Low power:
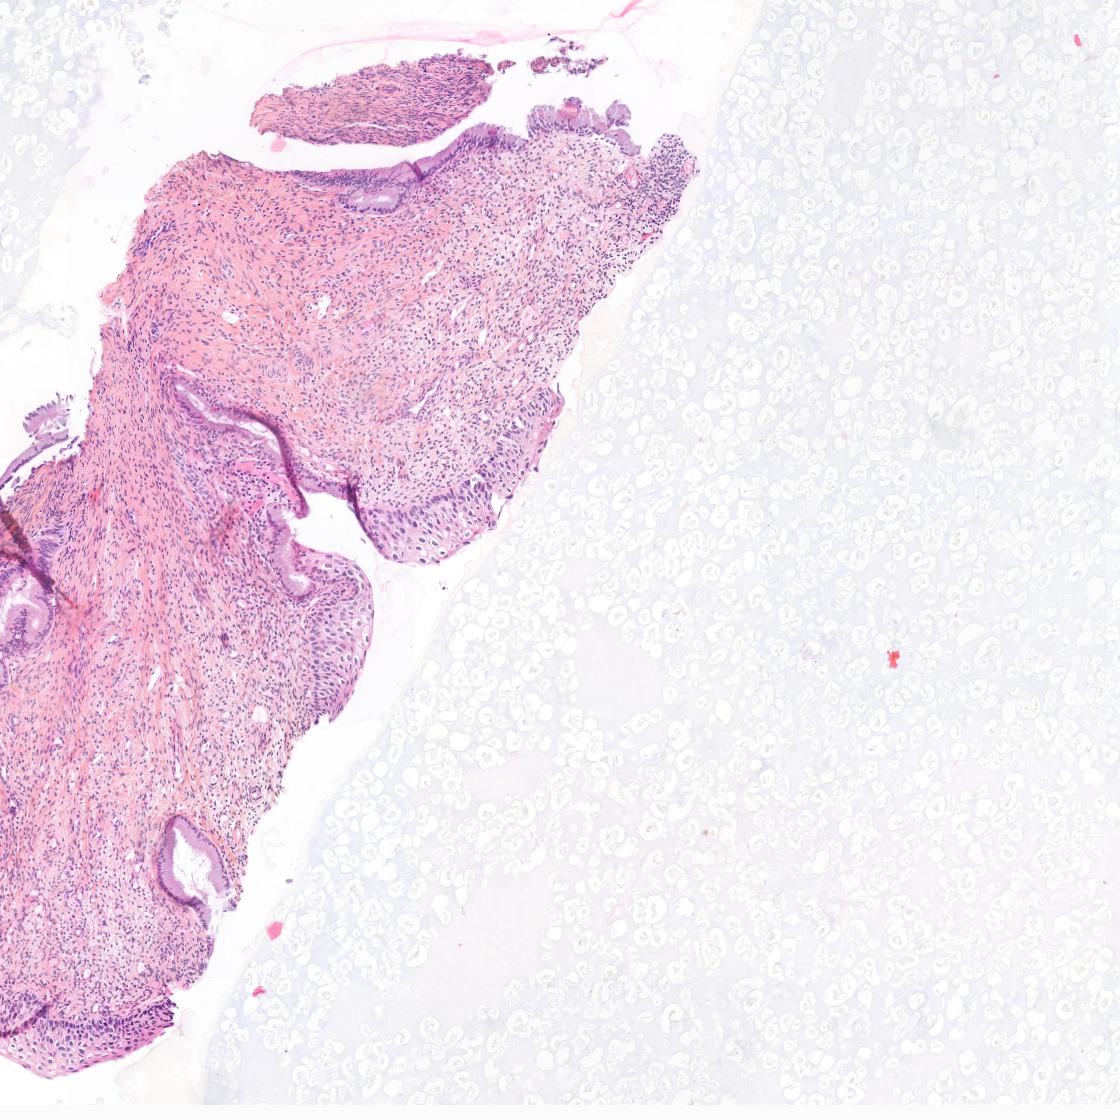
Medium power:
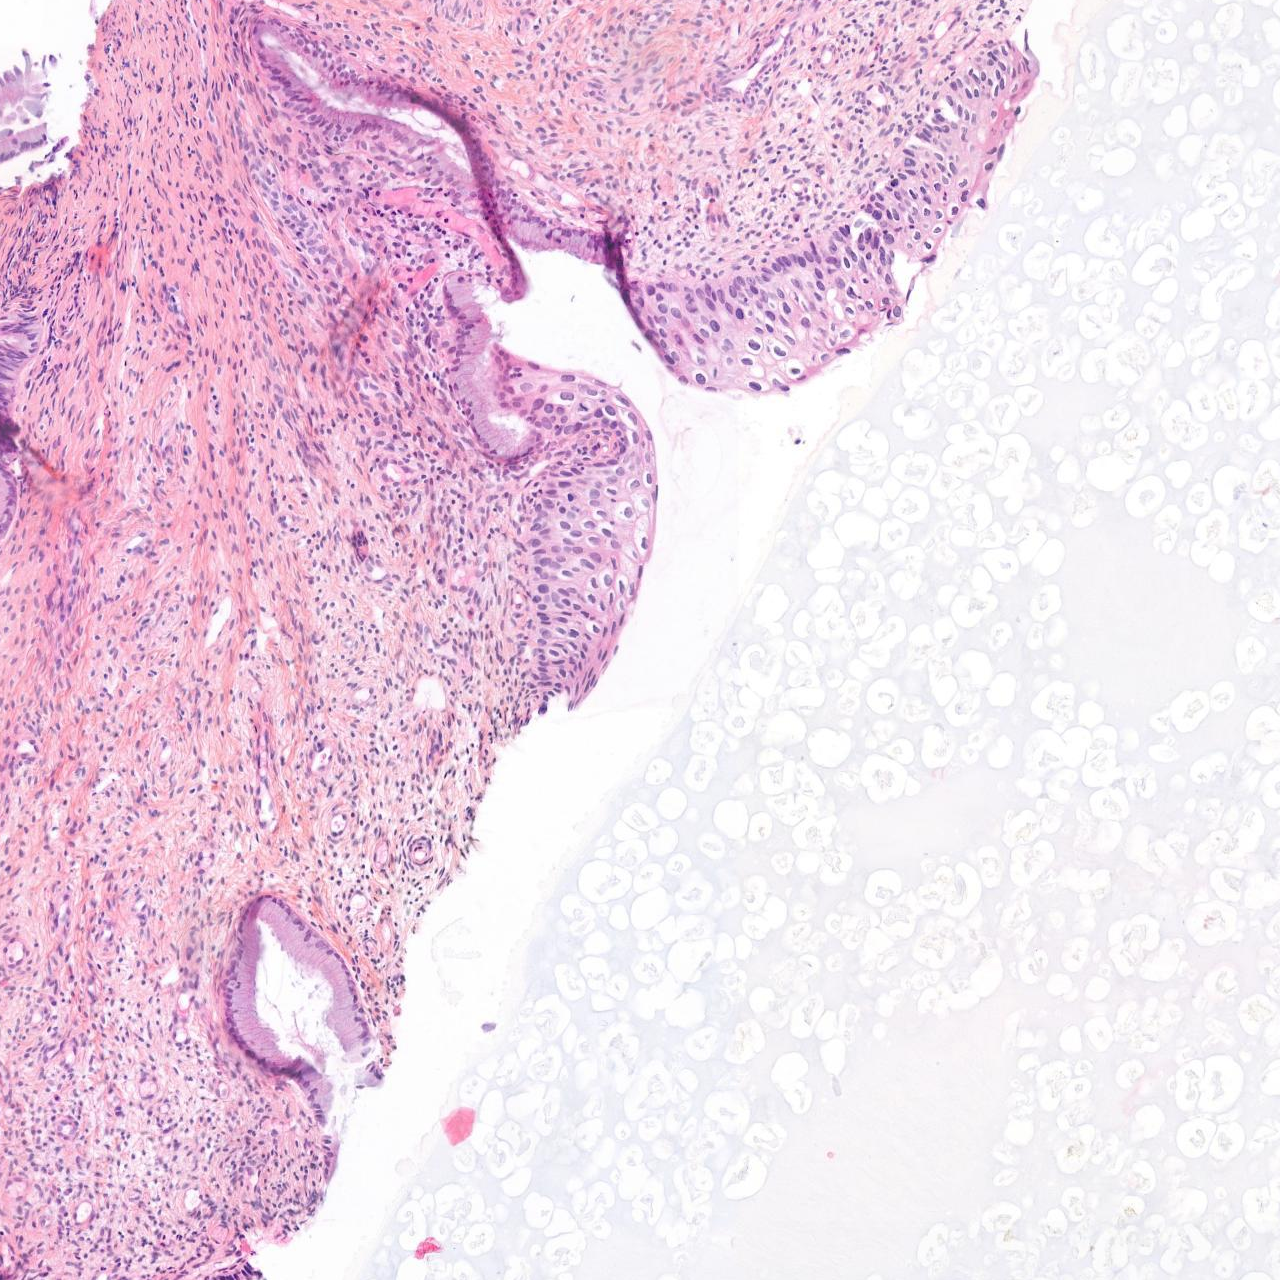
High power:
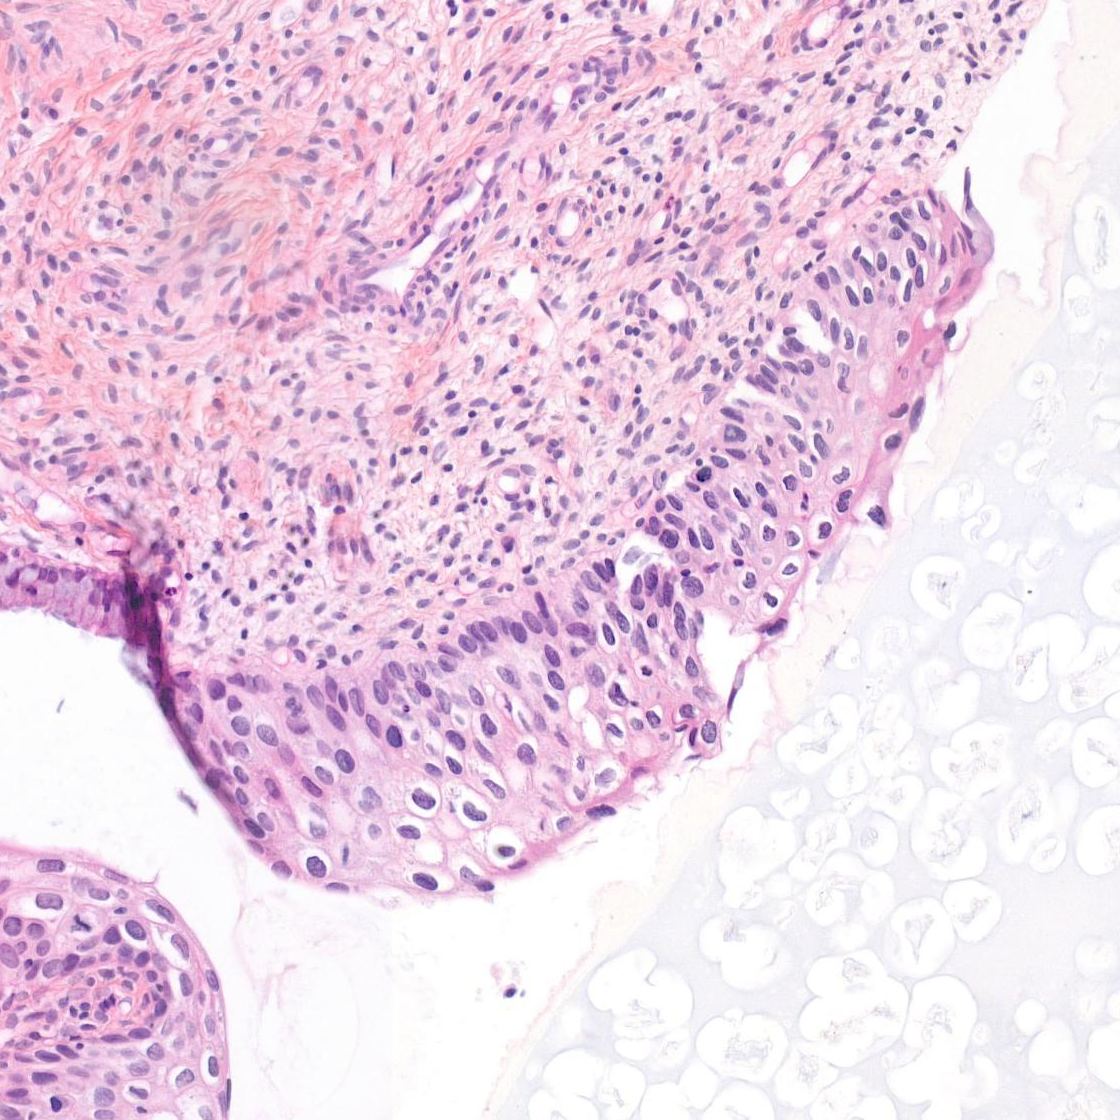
Biopsy of the uterine cervix.
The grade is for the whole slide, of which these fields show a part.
Slide grade: low-grade squamous intraepithelial lesion.